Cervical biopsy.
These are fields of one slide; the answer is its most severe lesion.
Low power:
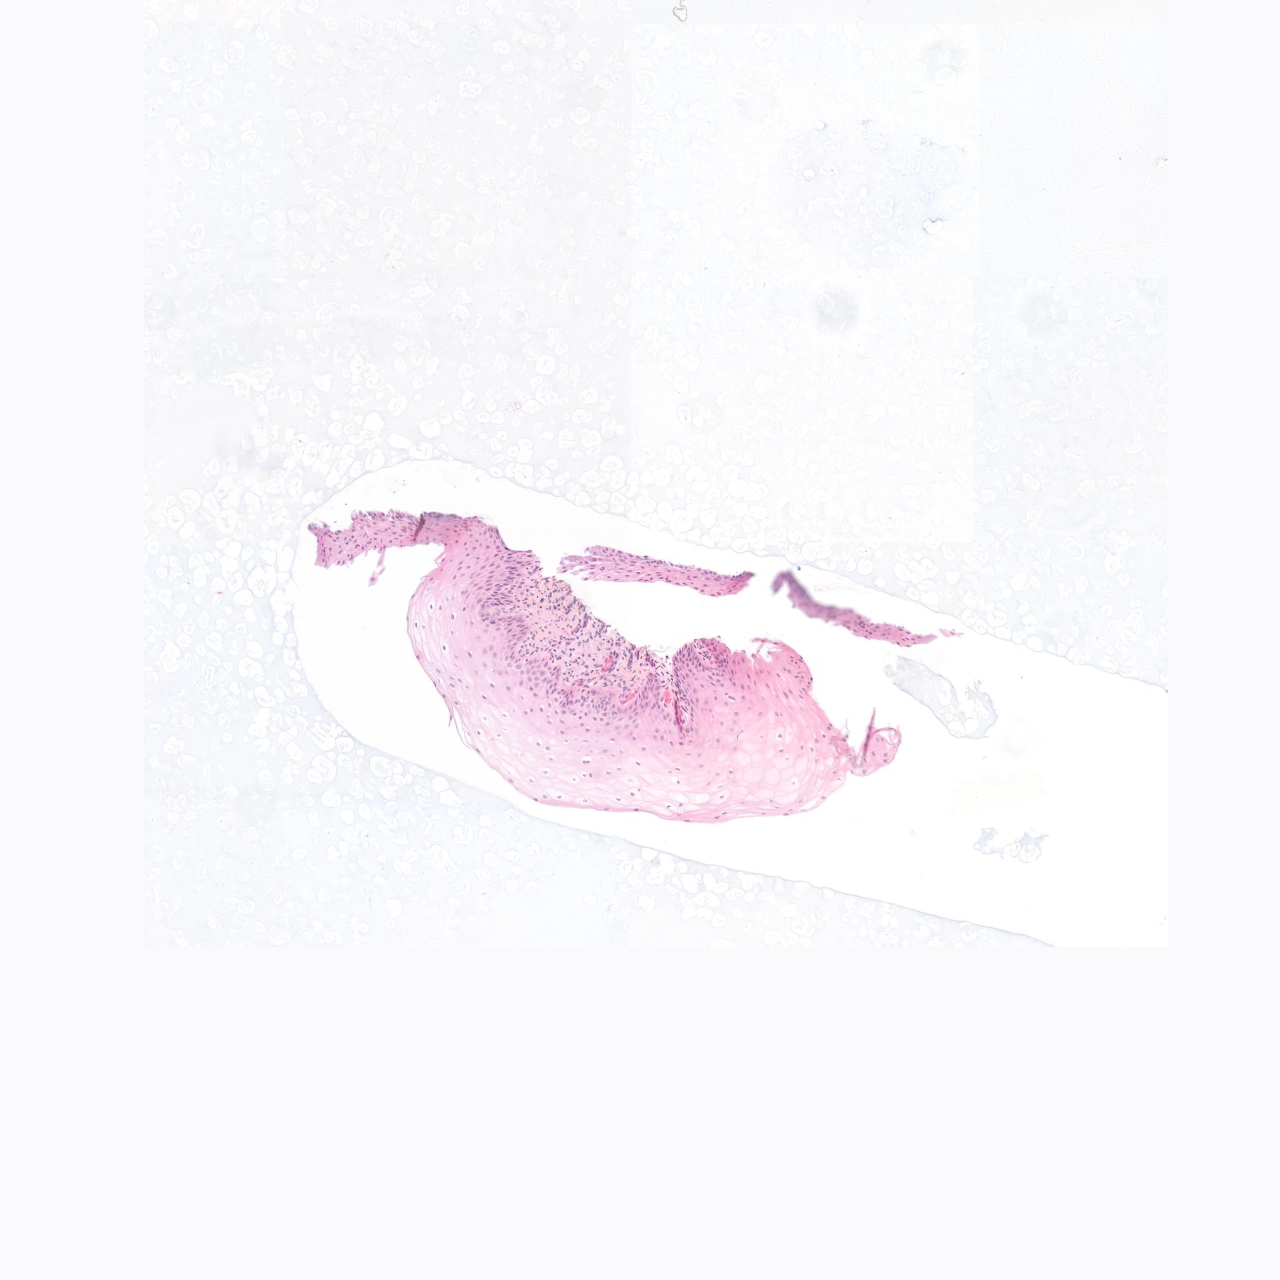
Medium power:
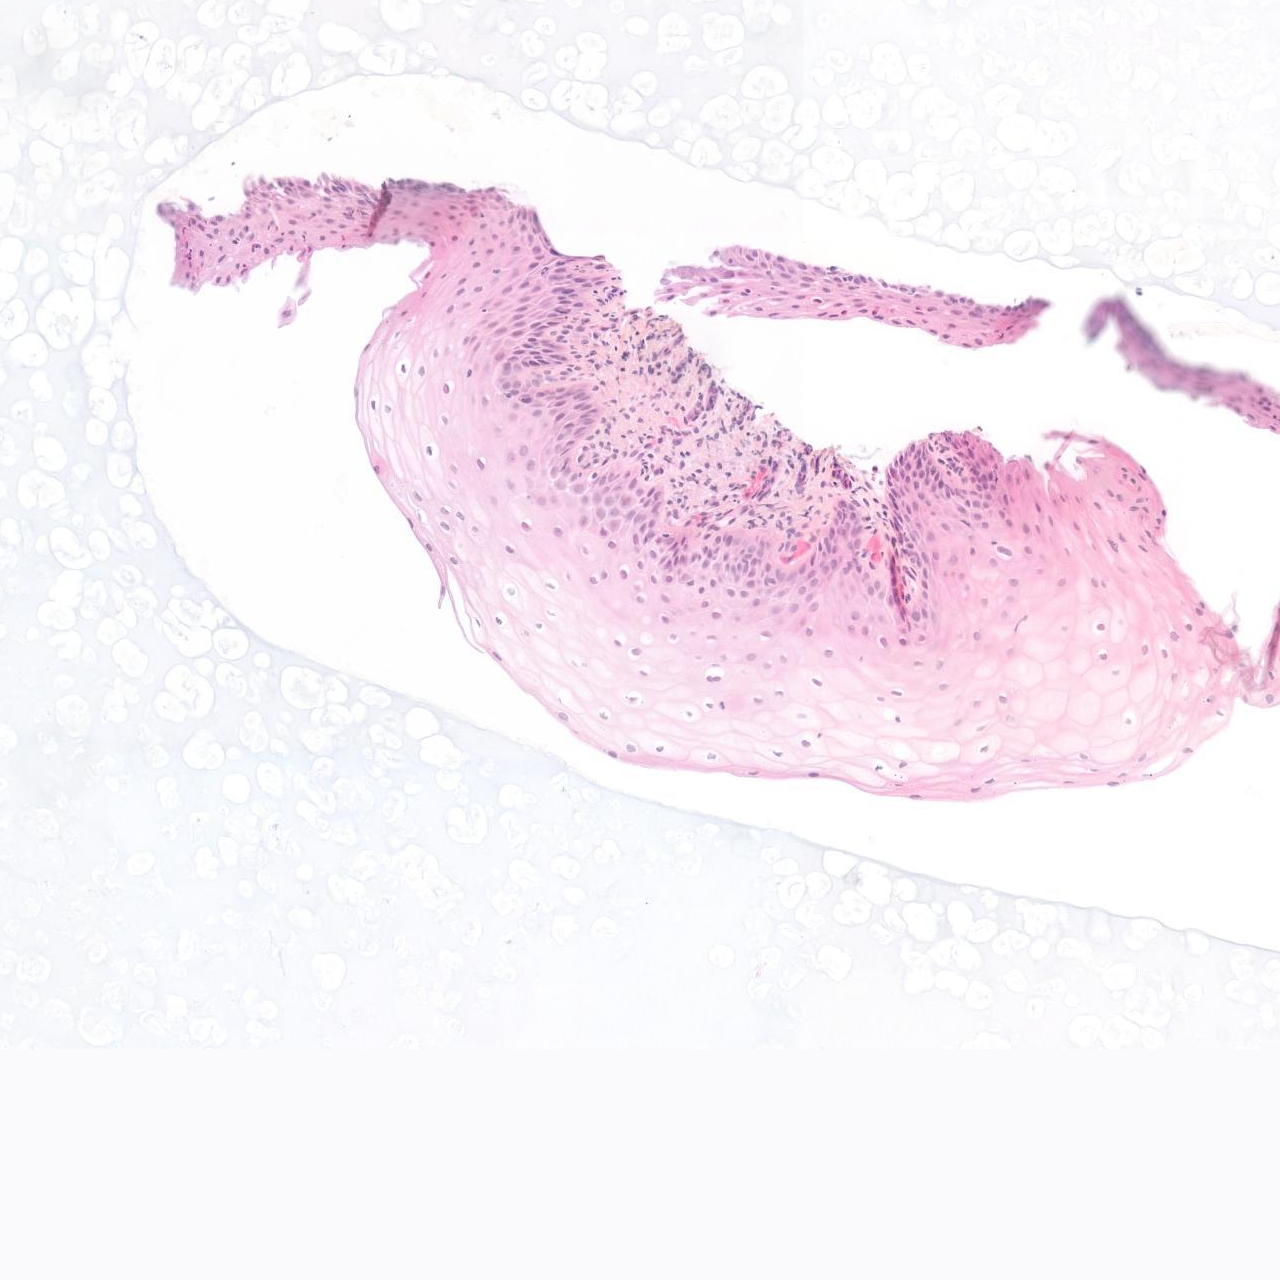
Most severe finding on the slide: benign (normal or subnormal).